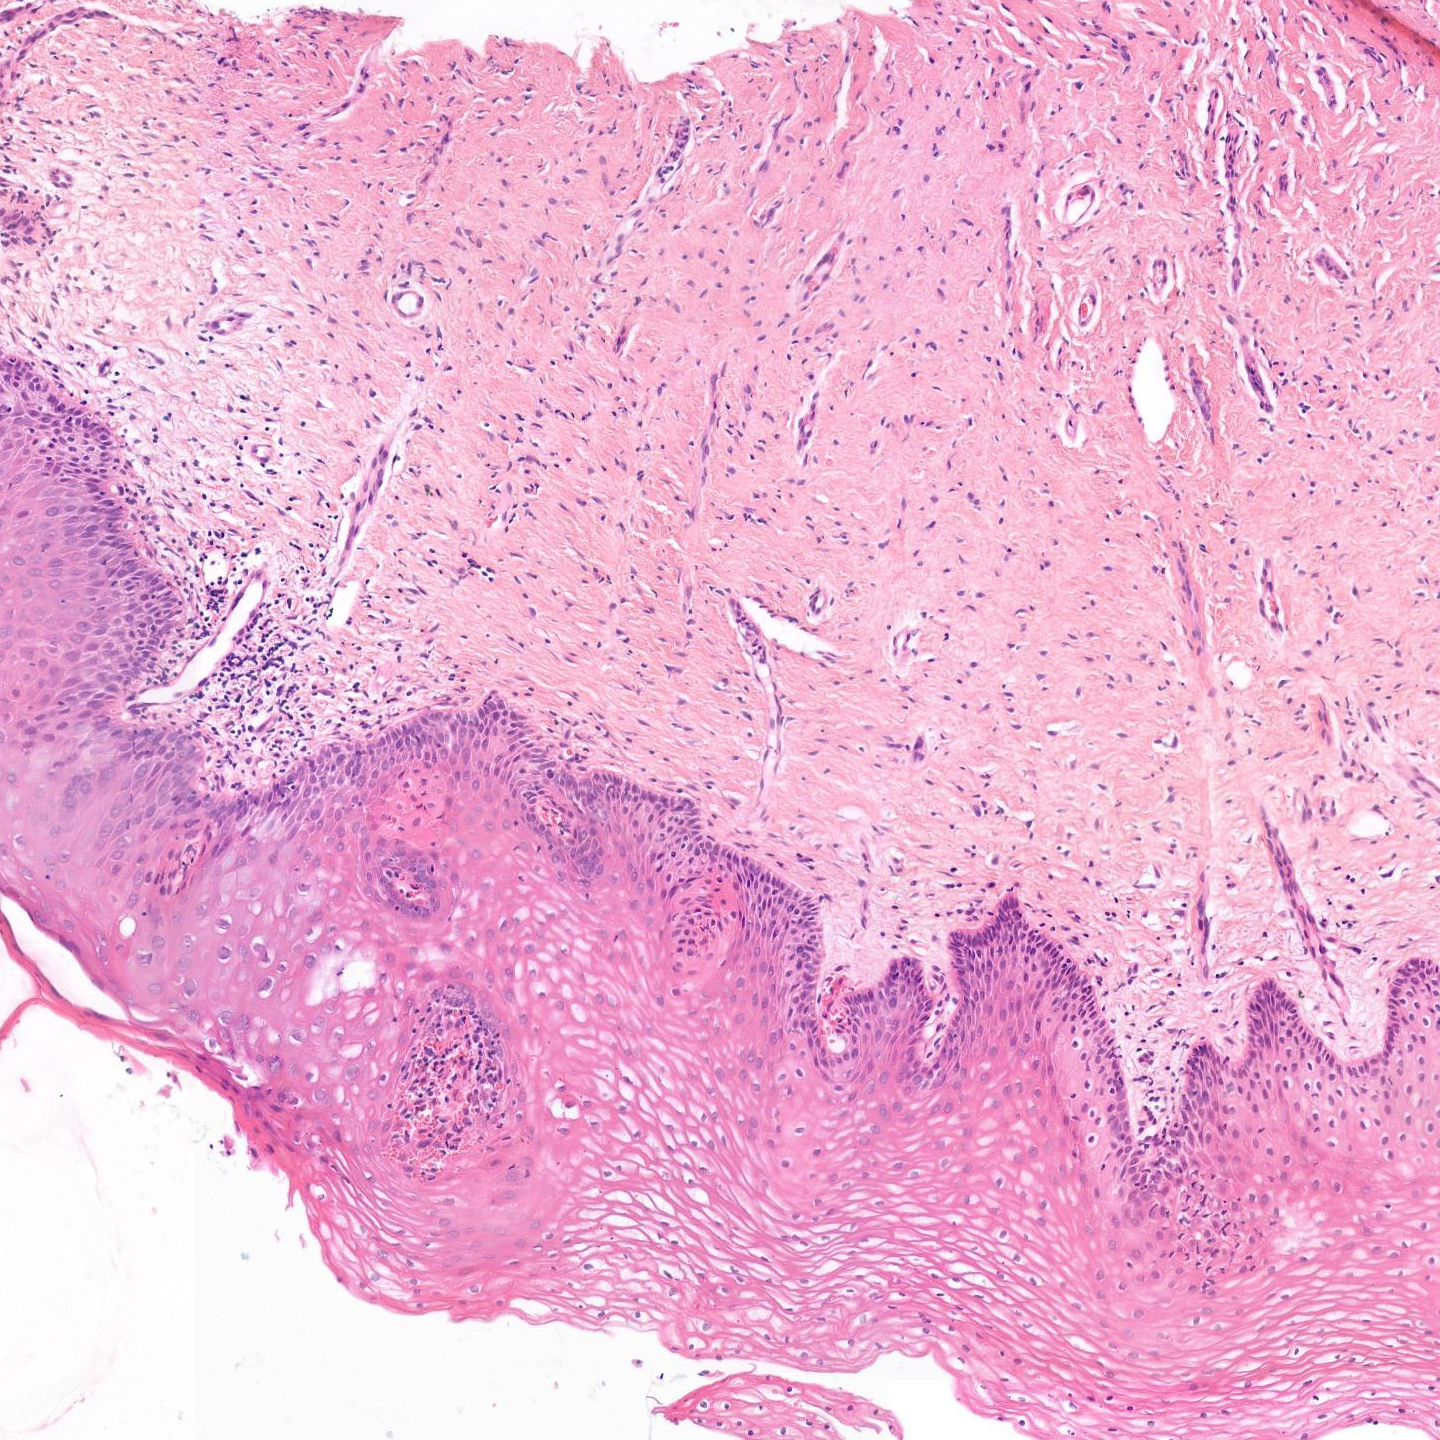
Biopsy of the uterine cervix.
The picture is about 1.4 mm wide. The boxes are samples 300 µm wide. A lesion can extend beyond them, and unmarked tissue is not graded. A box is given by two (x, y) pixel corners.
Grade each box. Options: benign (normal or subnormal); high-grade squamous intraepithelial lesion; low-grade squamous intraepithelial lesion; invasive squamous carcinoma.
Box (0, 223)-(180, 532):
Low-grade squamous intraepithelial lesion.
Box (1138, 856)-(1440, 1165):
Benign (normal or subnormal).
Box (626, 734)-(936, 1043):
Benign (normal or subnormal).